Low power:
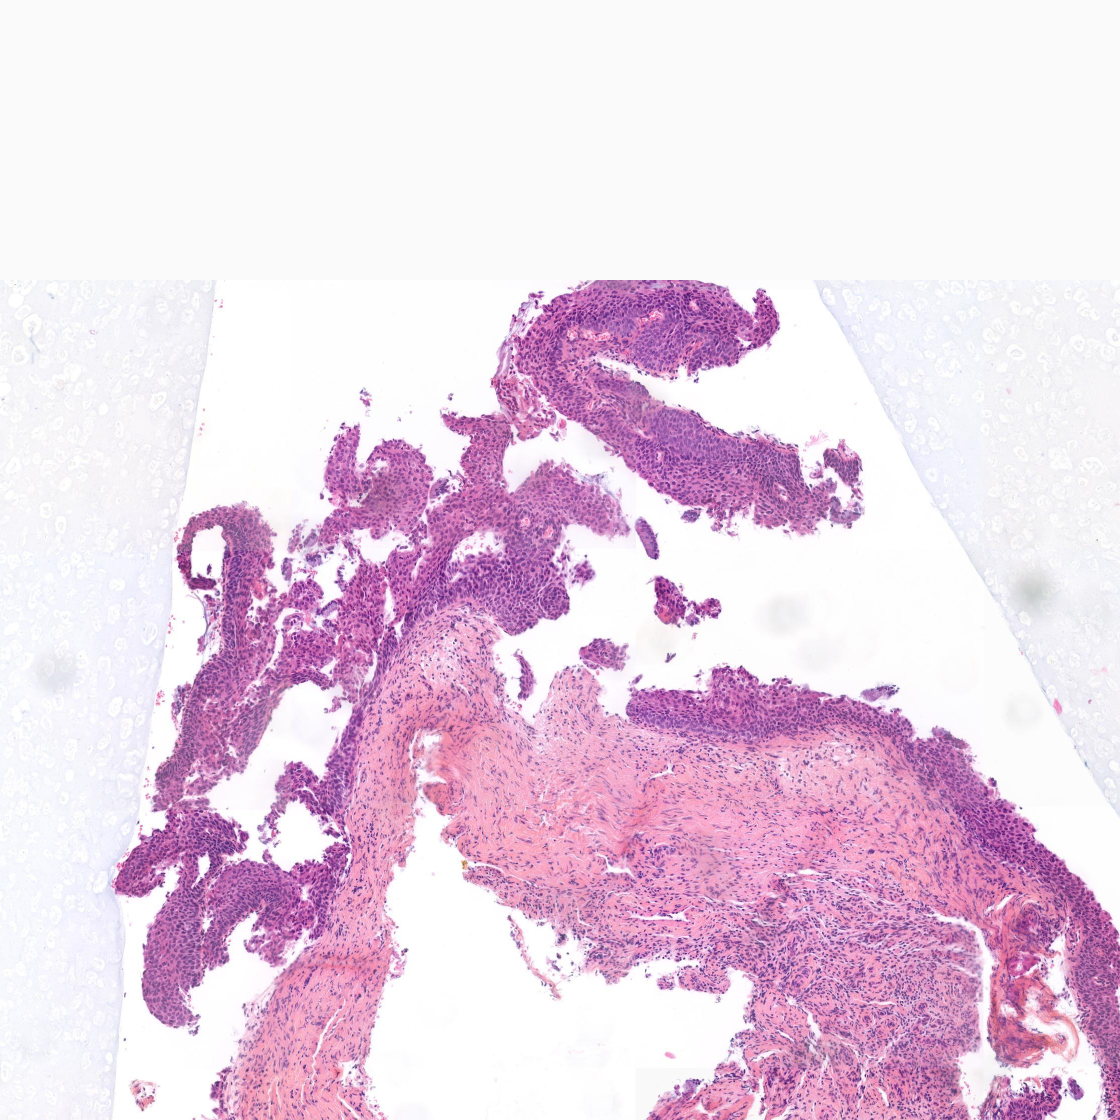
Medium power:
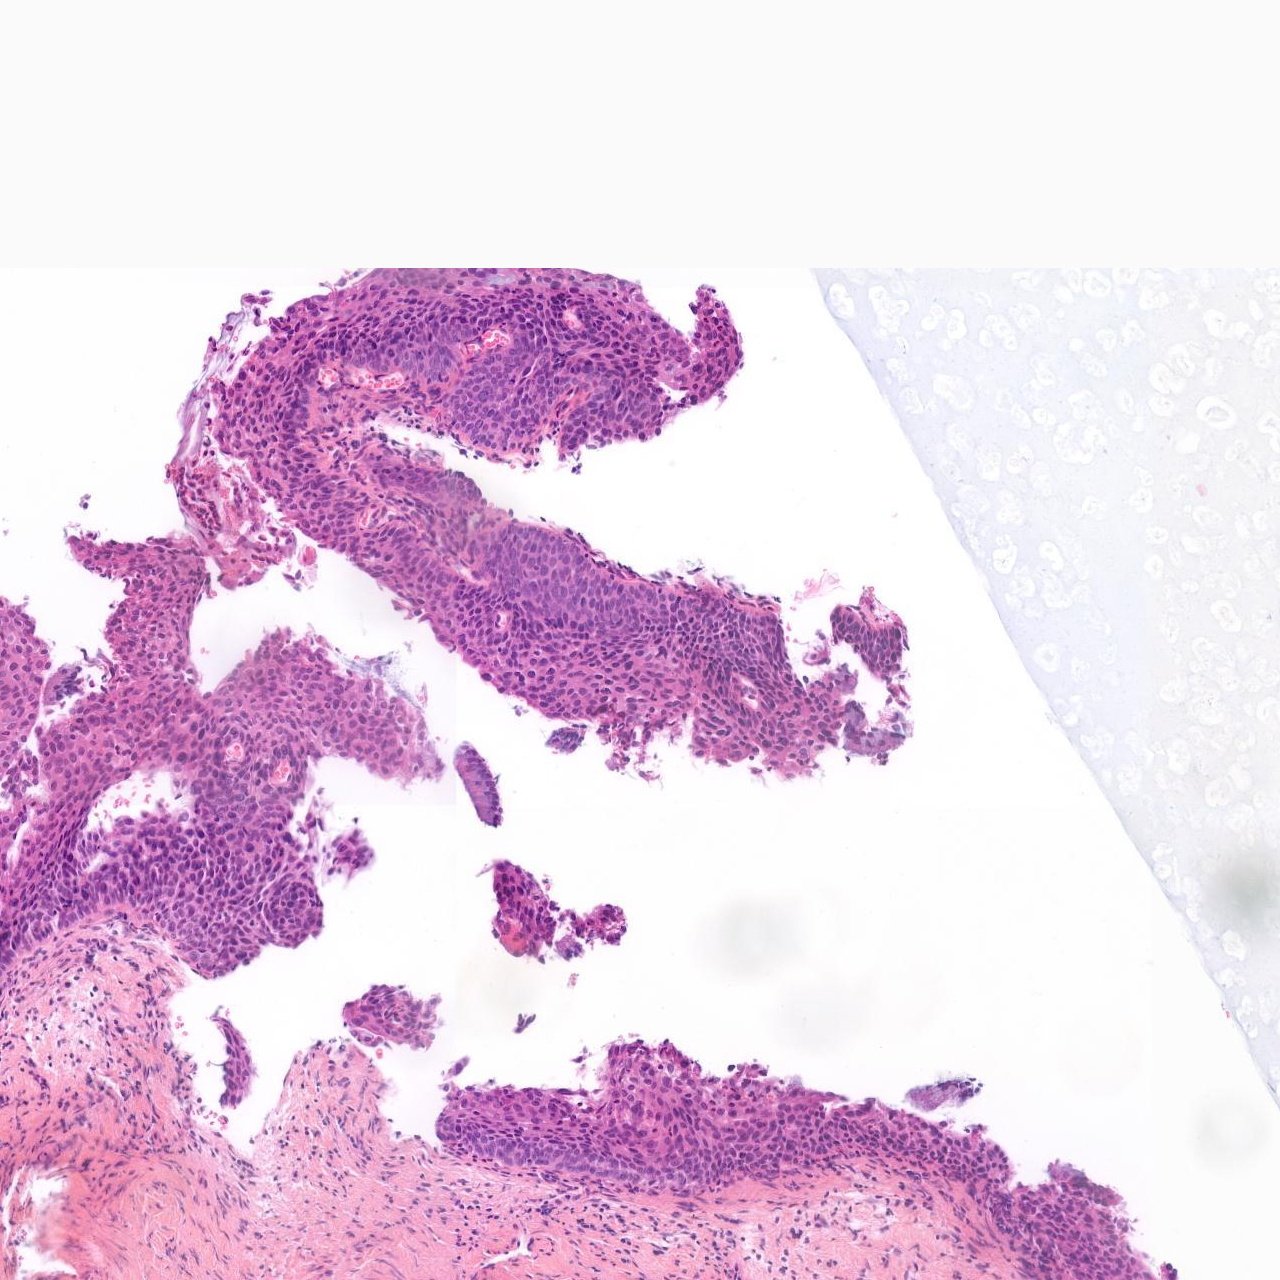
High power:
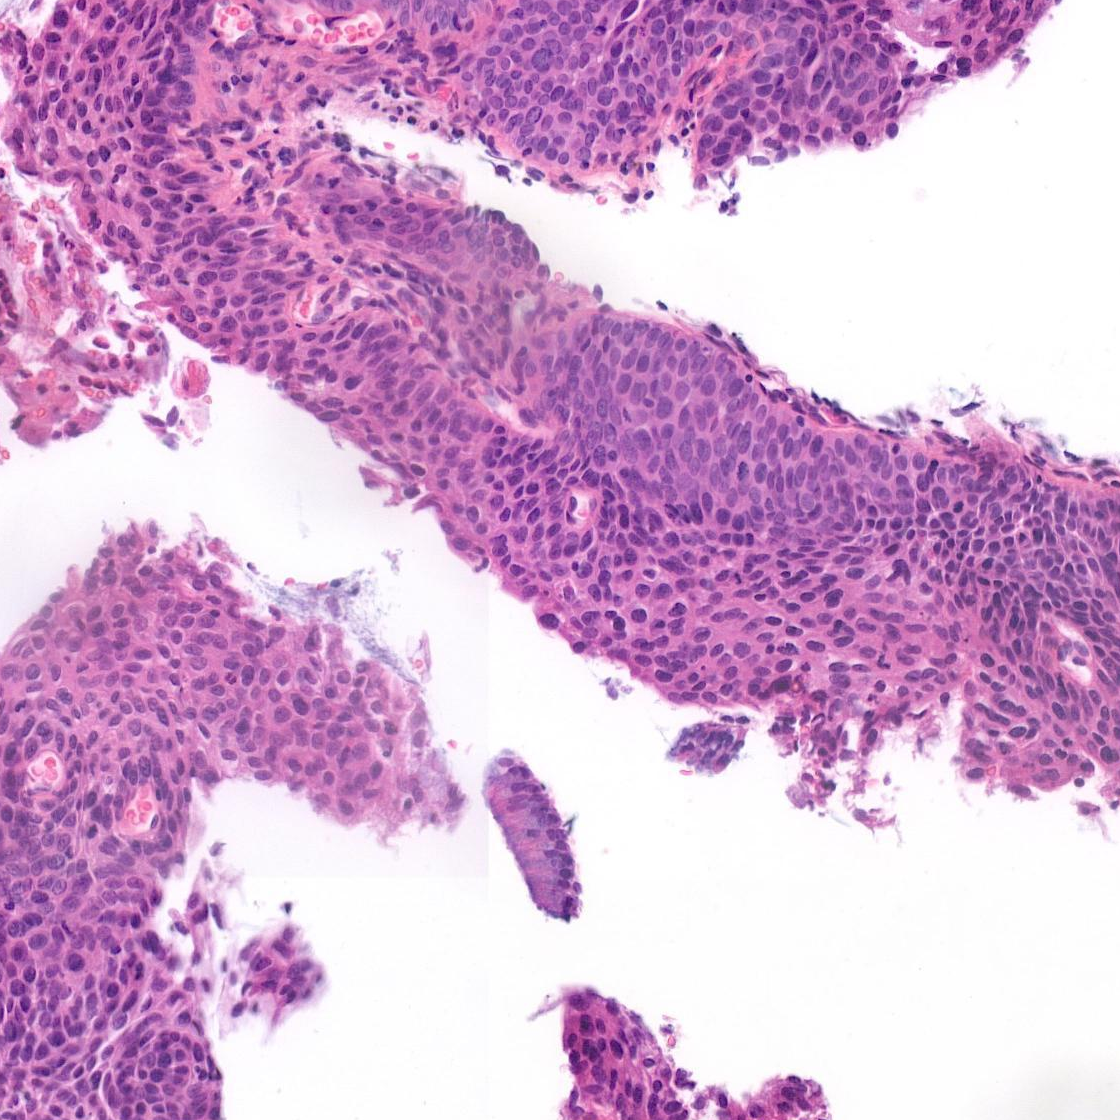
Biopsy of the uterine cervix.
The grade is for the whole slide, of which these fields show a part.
Most severe finding on the slide: HSIL (high-grade squamous intraepithelial lesion).